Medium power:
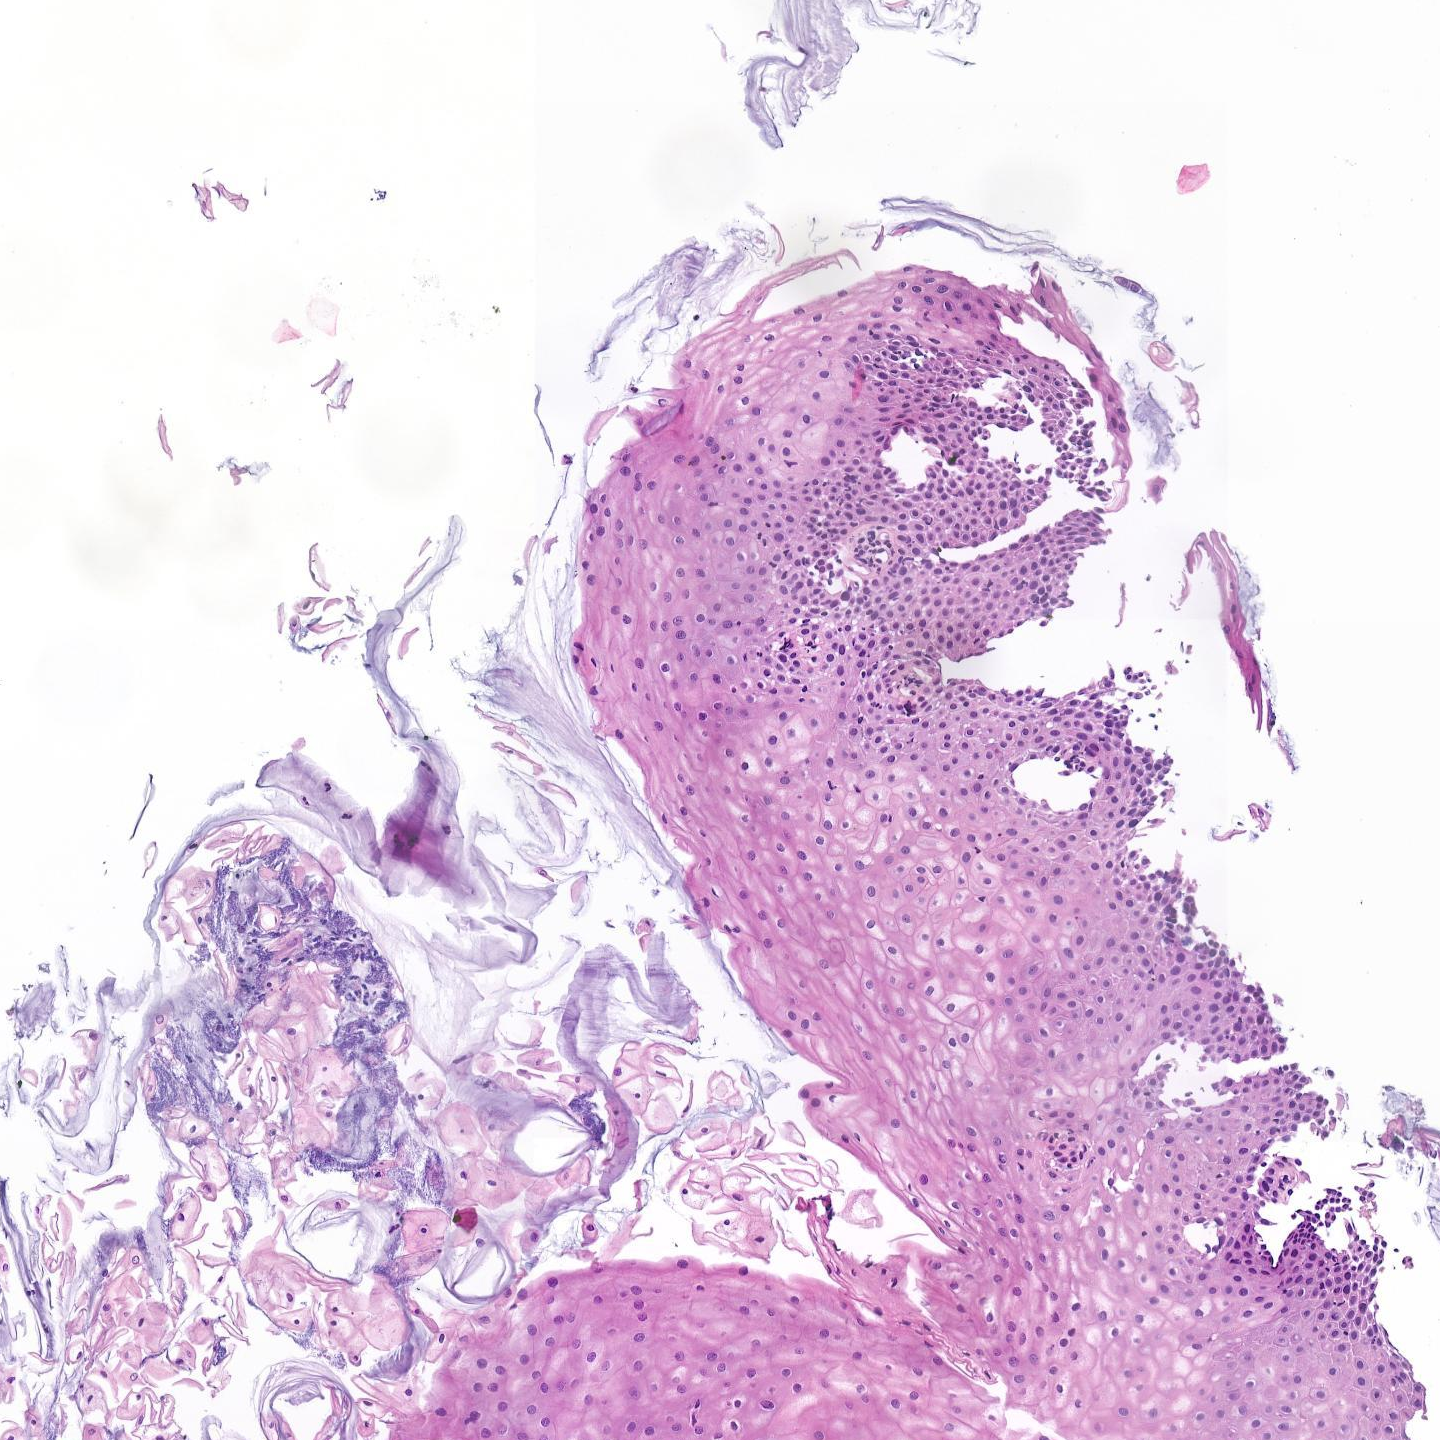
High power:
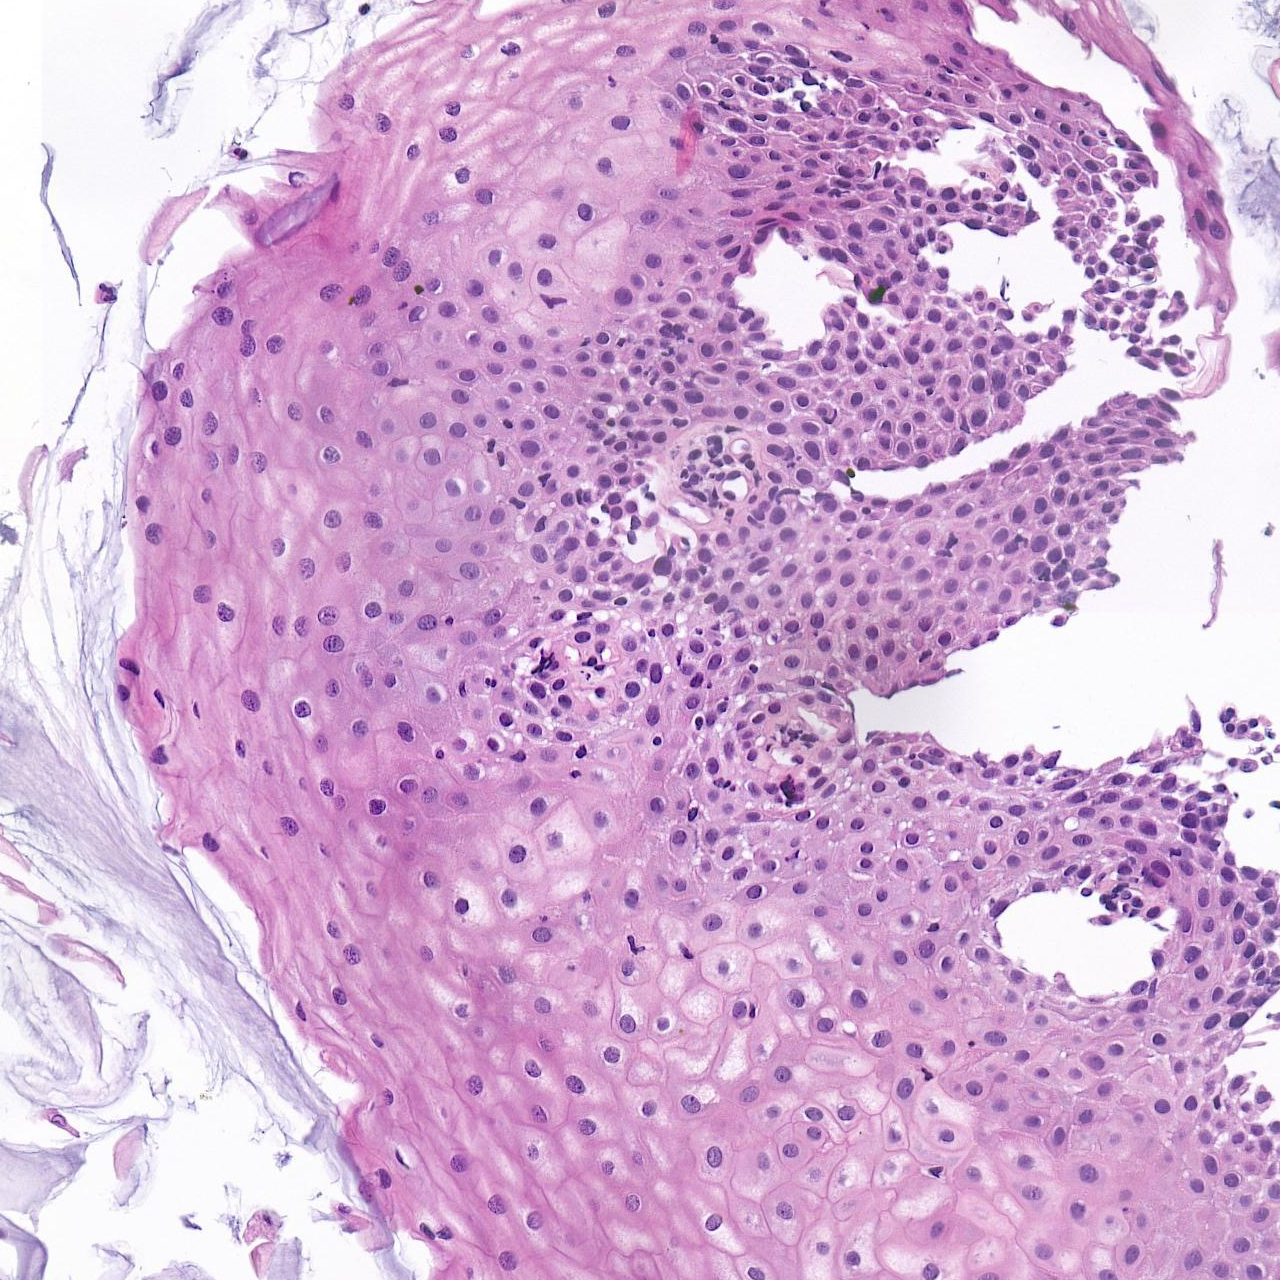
Cervical biopsy.
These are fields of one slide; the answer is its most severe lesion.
Benign.